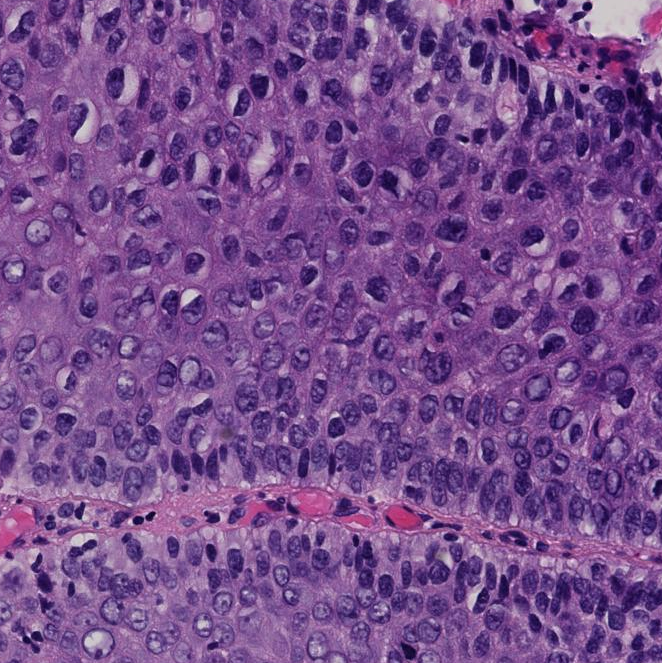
Cervical biopsy.
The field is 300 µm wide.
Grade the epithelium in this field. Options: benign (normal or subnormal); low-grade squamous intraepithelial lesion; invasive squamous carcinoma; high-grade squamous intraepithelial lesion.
High-grade squamous intraepithelial lesion.